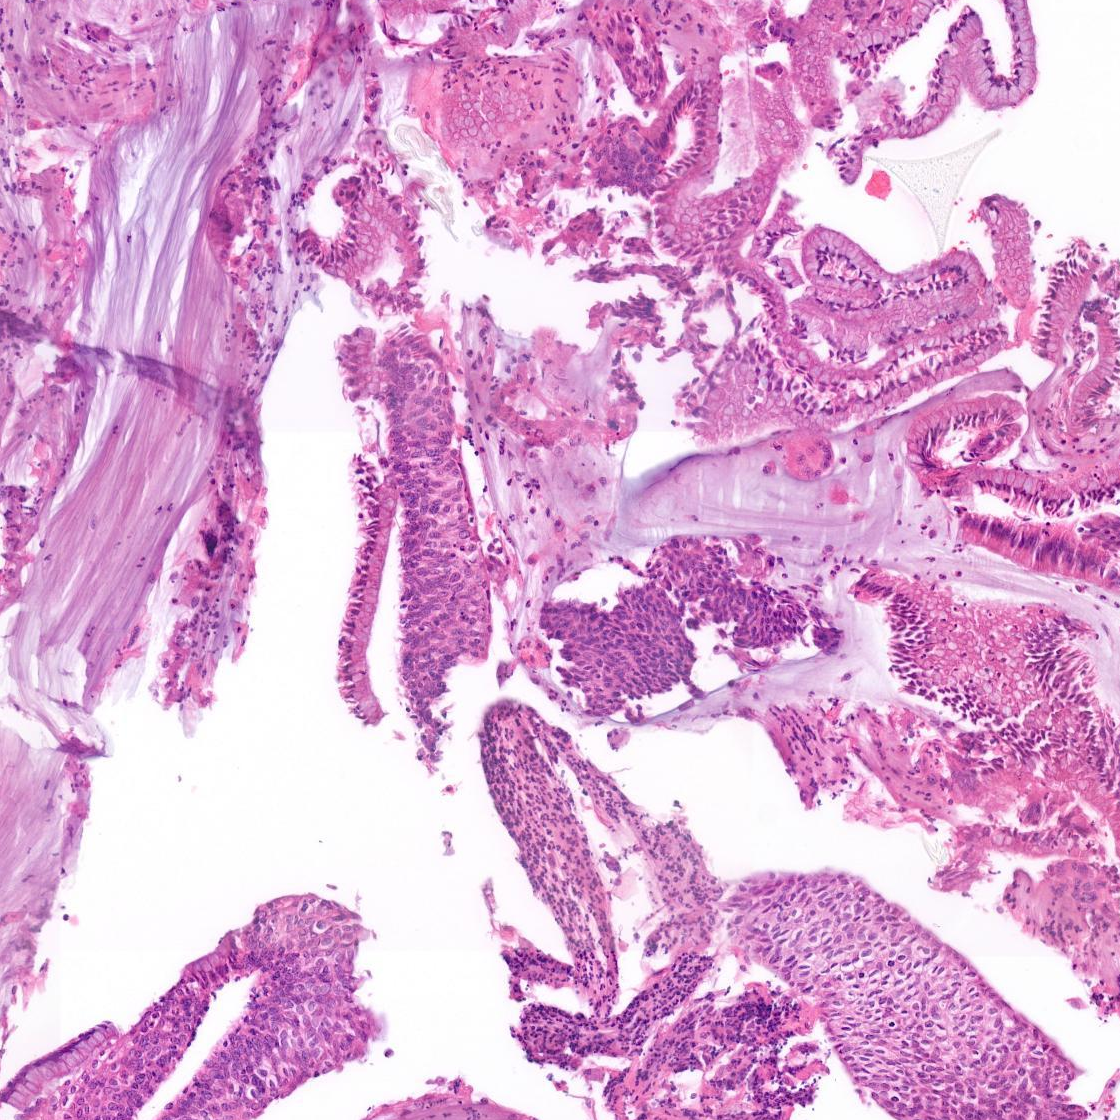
Biopsy of the uterine cervix.
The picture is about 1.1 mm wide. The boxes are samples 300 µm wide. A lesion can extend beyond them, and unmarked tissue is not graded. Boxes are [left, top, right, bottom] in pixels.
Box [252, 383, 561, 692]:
High-grade squamous intraepithelial lesion.
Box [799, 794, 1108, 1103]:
High-grade squamous intraepithelial lesion.